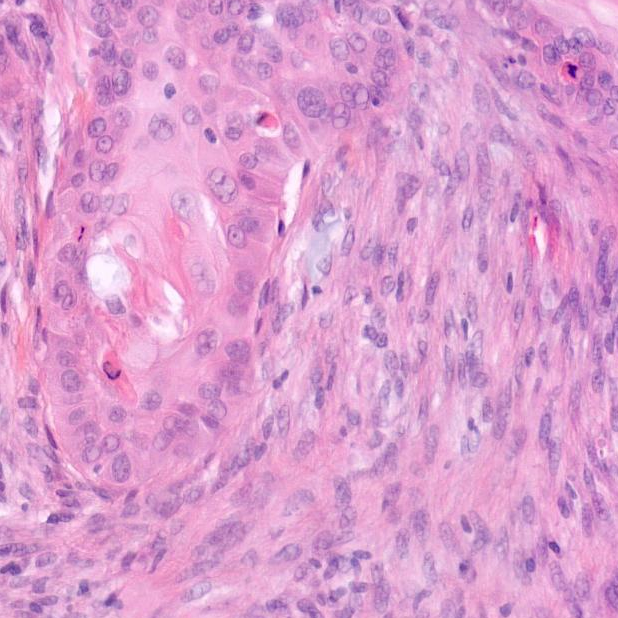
Cervical biopsy.
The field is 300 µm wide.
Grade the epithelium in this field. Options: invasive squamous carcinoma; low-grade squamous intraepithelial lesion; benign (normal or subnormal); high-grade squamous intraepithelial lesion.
Invasive squamous carcinoma.